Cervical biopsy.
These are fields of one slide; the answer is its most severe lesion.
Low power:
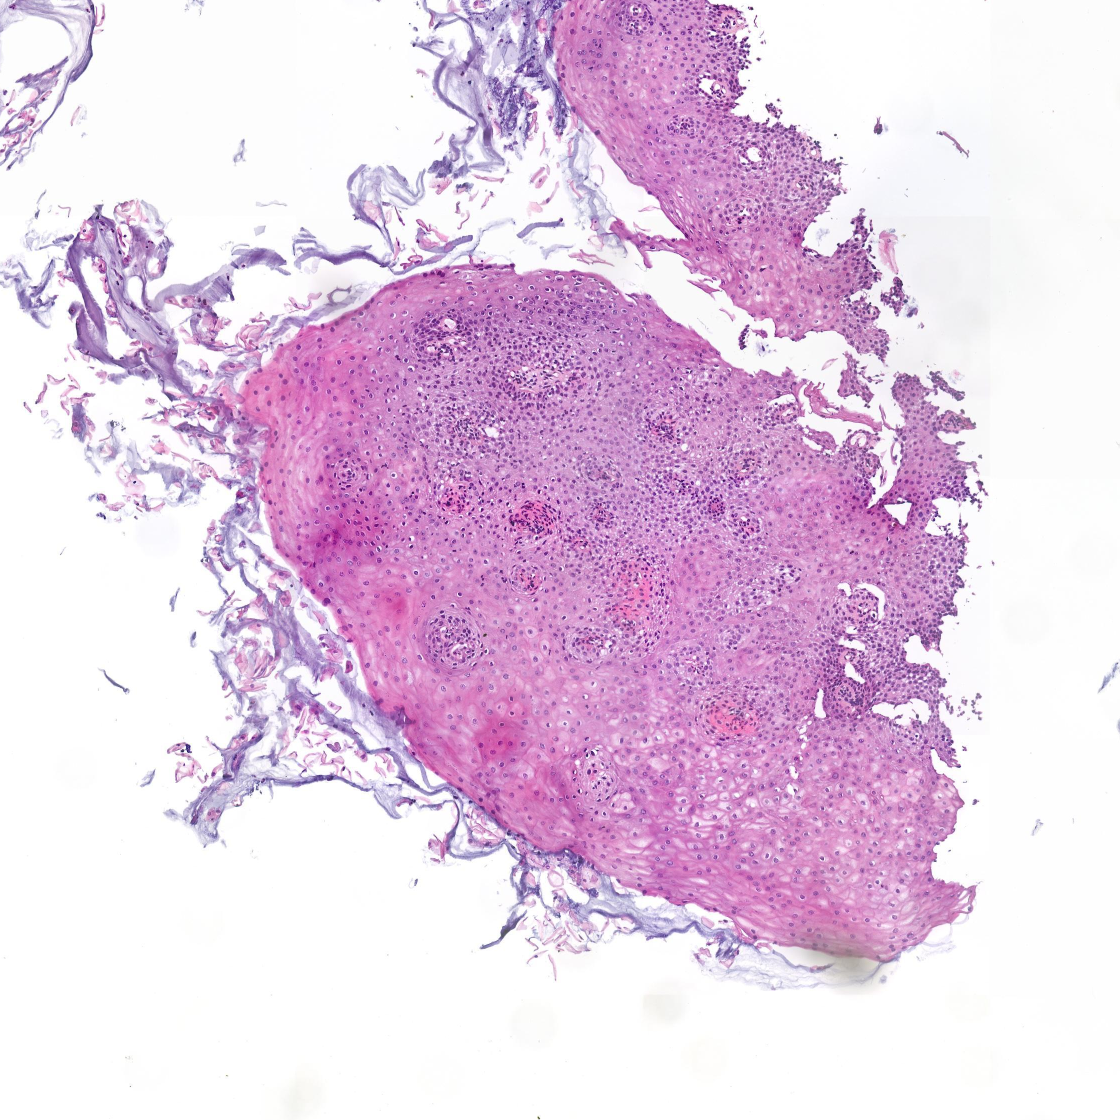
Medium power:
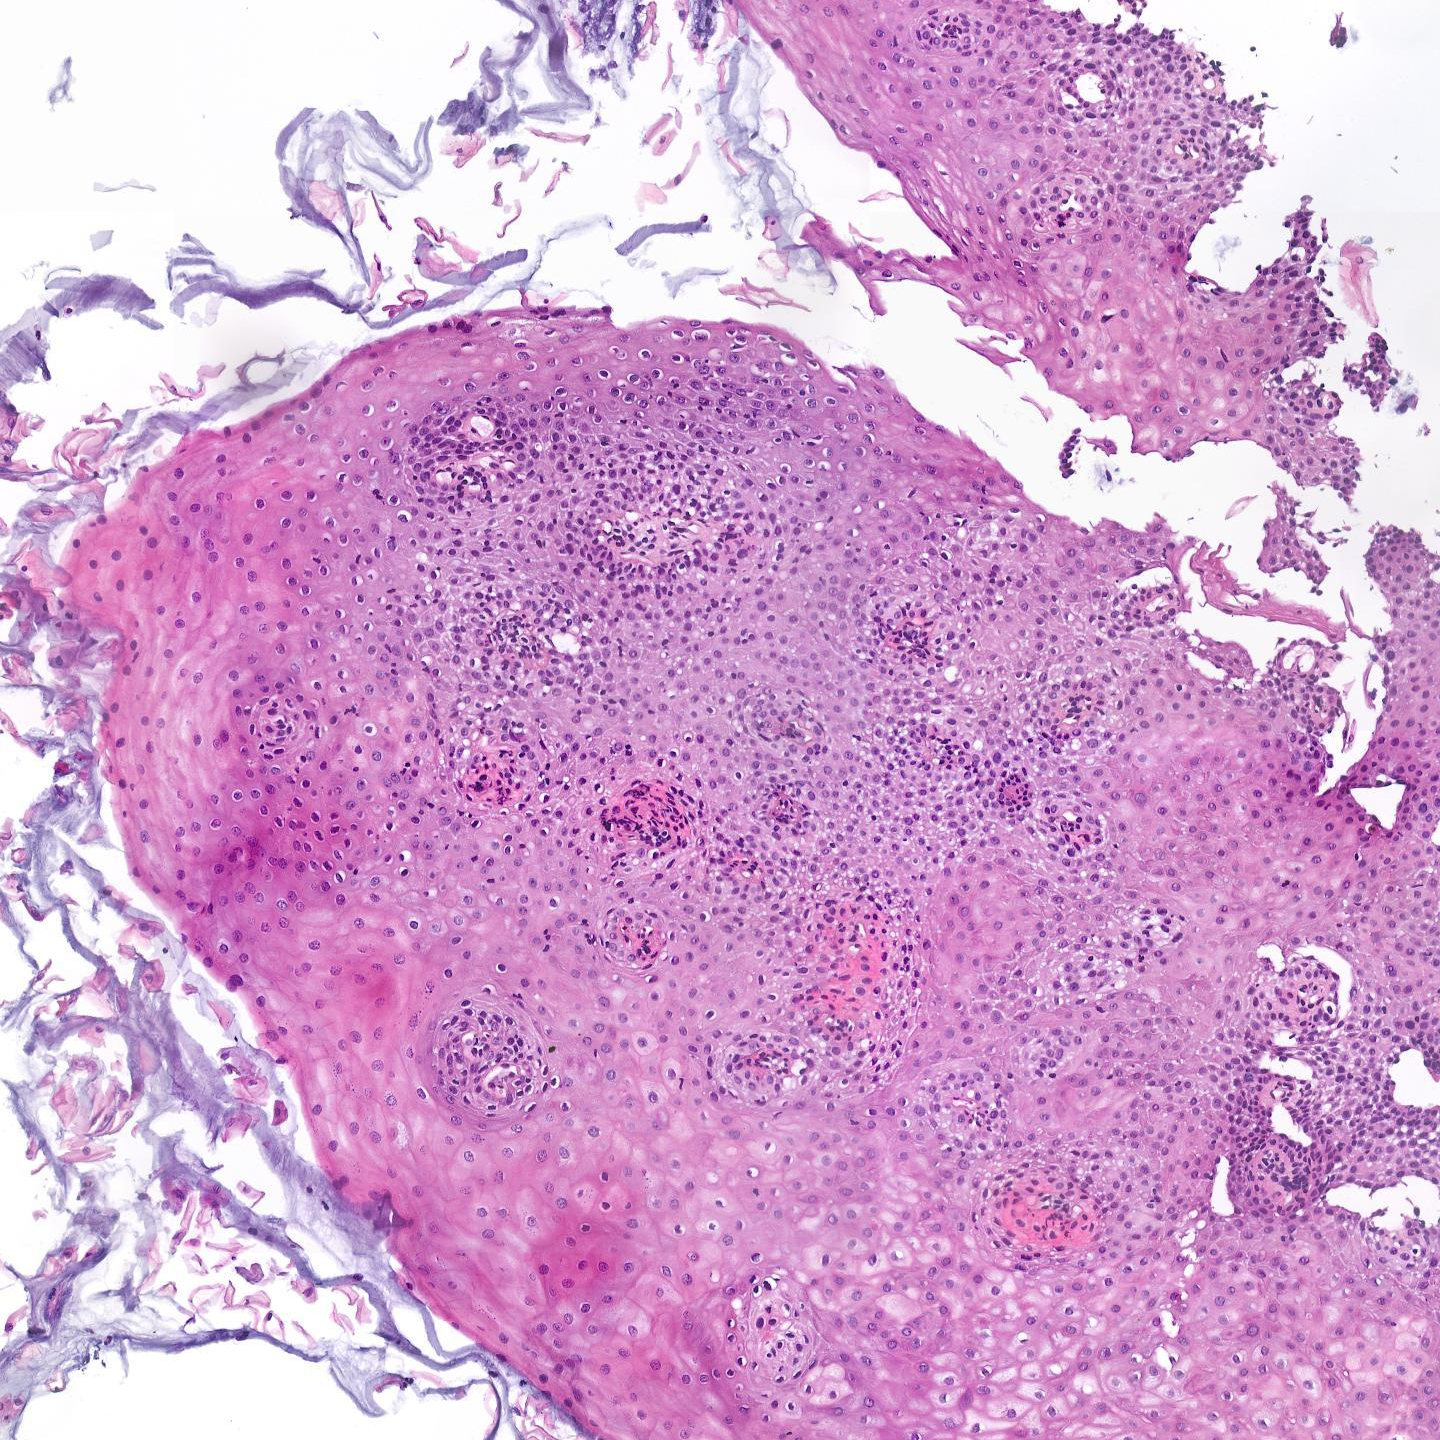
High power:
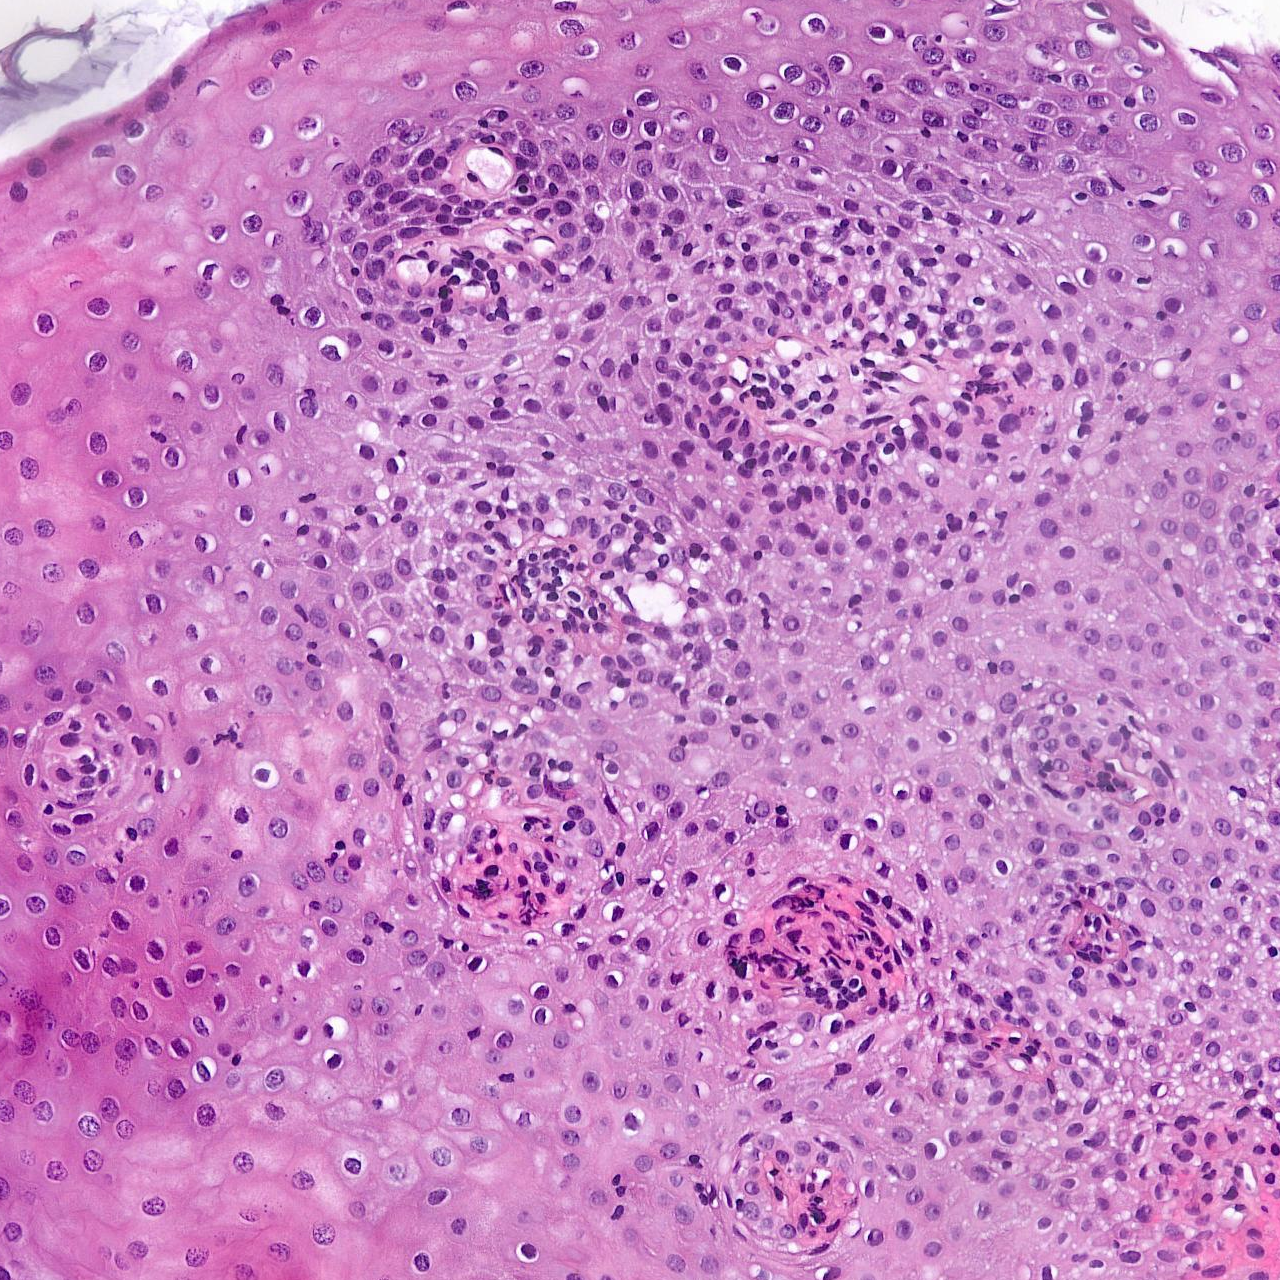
Benign (normal or subnormal).